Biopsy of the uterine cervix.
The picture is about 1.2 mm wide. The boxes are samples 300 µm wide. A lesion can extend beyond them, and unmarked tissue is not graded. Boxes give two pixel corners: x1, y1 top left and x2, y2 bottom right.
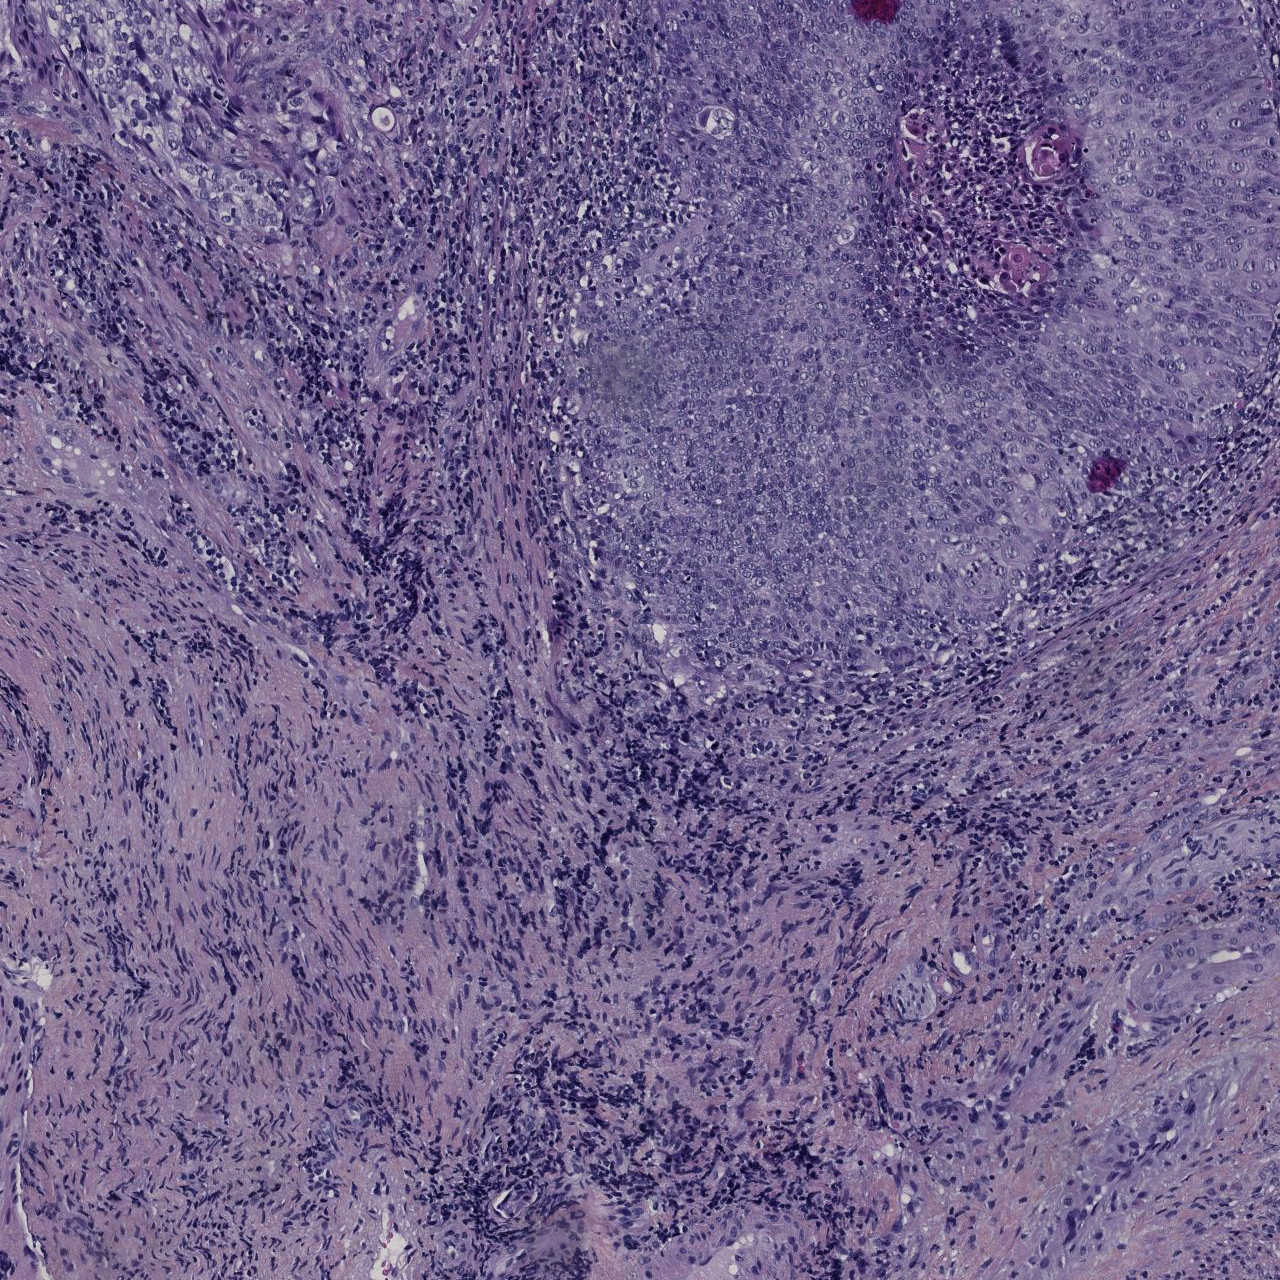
Invasive cancer (squamous carcinoma): x1=652 y1=473 x2=983 y2=804